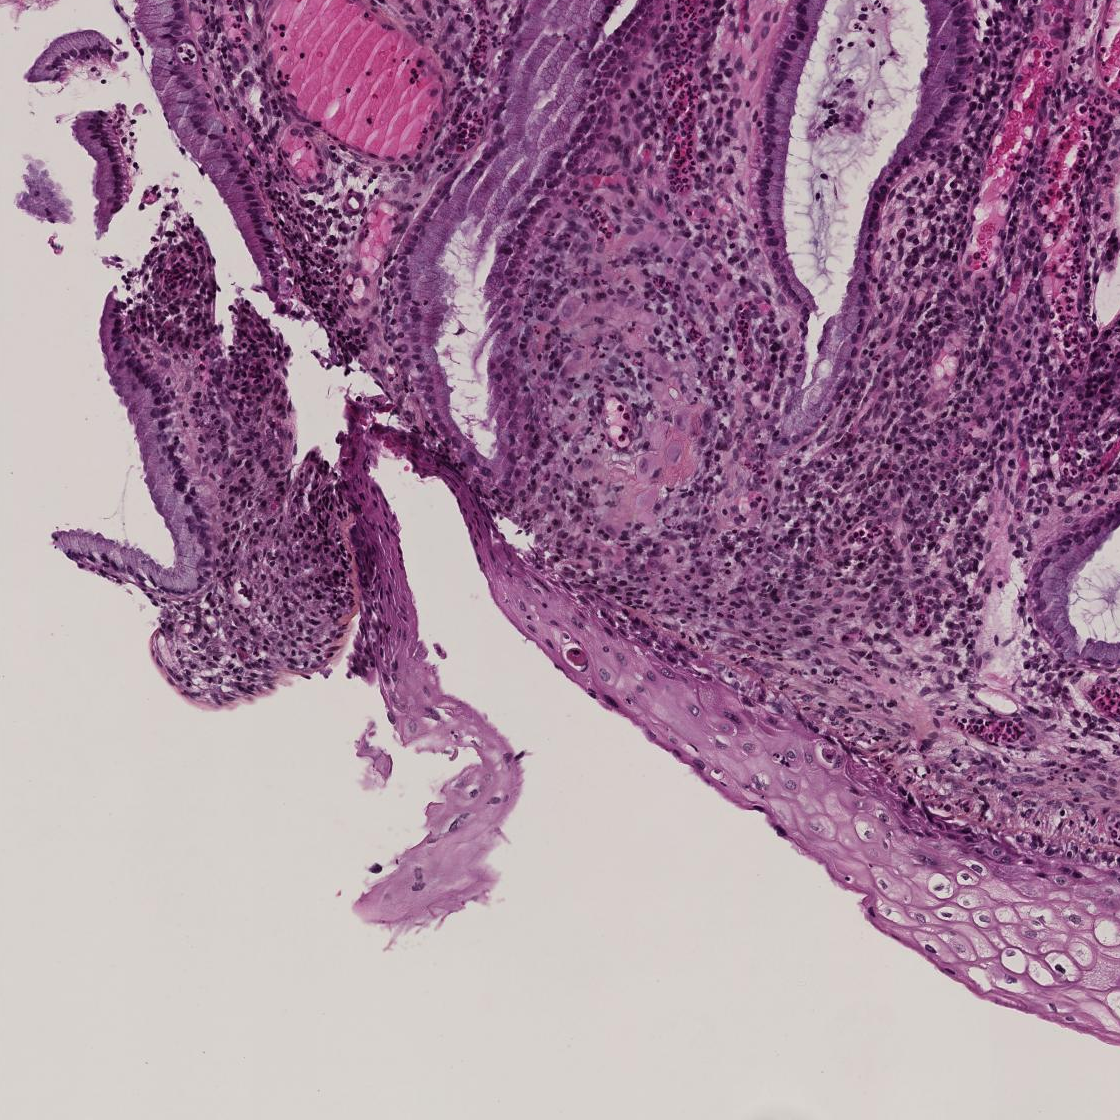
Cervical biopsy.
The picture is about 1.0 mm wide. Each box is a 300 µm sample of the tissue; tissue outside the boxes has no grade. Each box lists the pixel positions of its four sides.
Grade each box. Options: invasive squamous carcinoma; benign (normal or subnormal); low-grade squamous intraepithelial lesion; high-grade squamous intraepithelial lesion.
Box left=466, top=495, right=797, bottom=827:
Low-grade squamous intraepithelial lesion.